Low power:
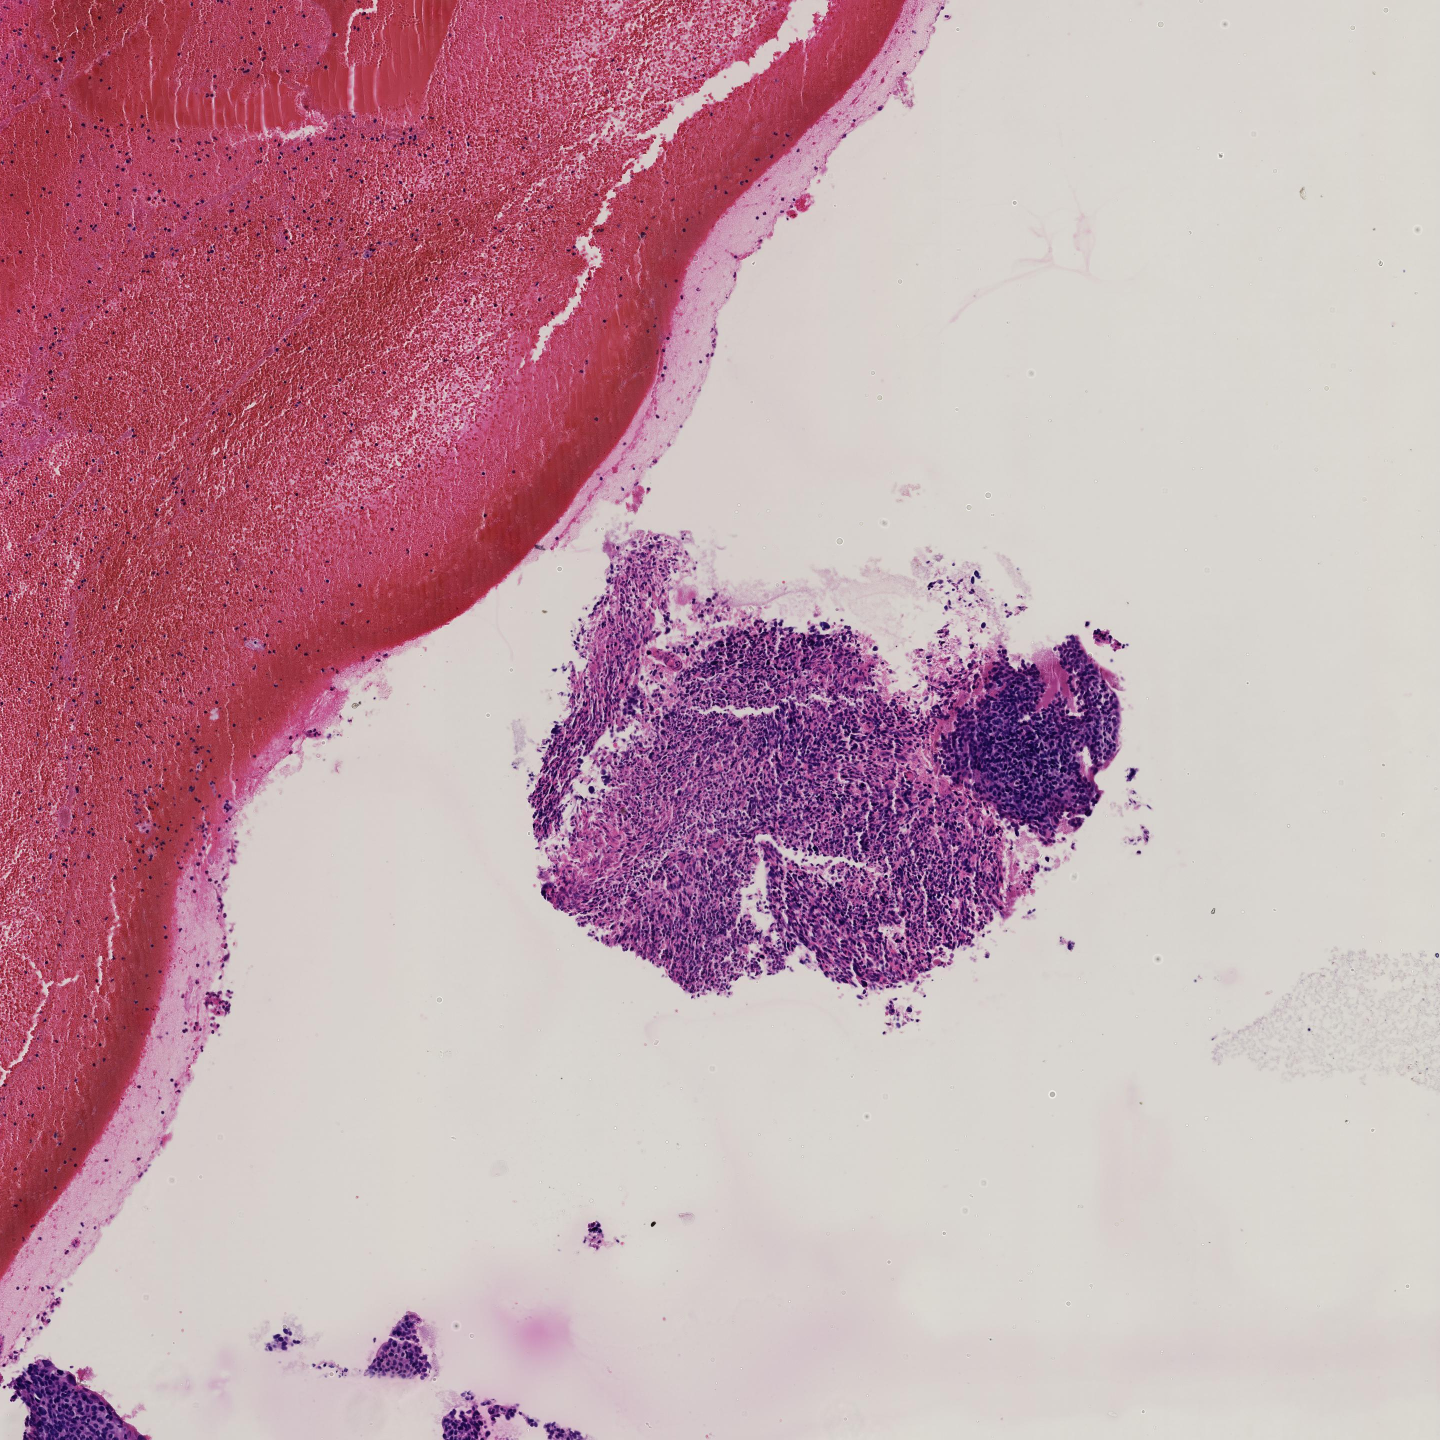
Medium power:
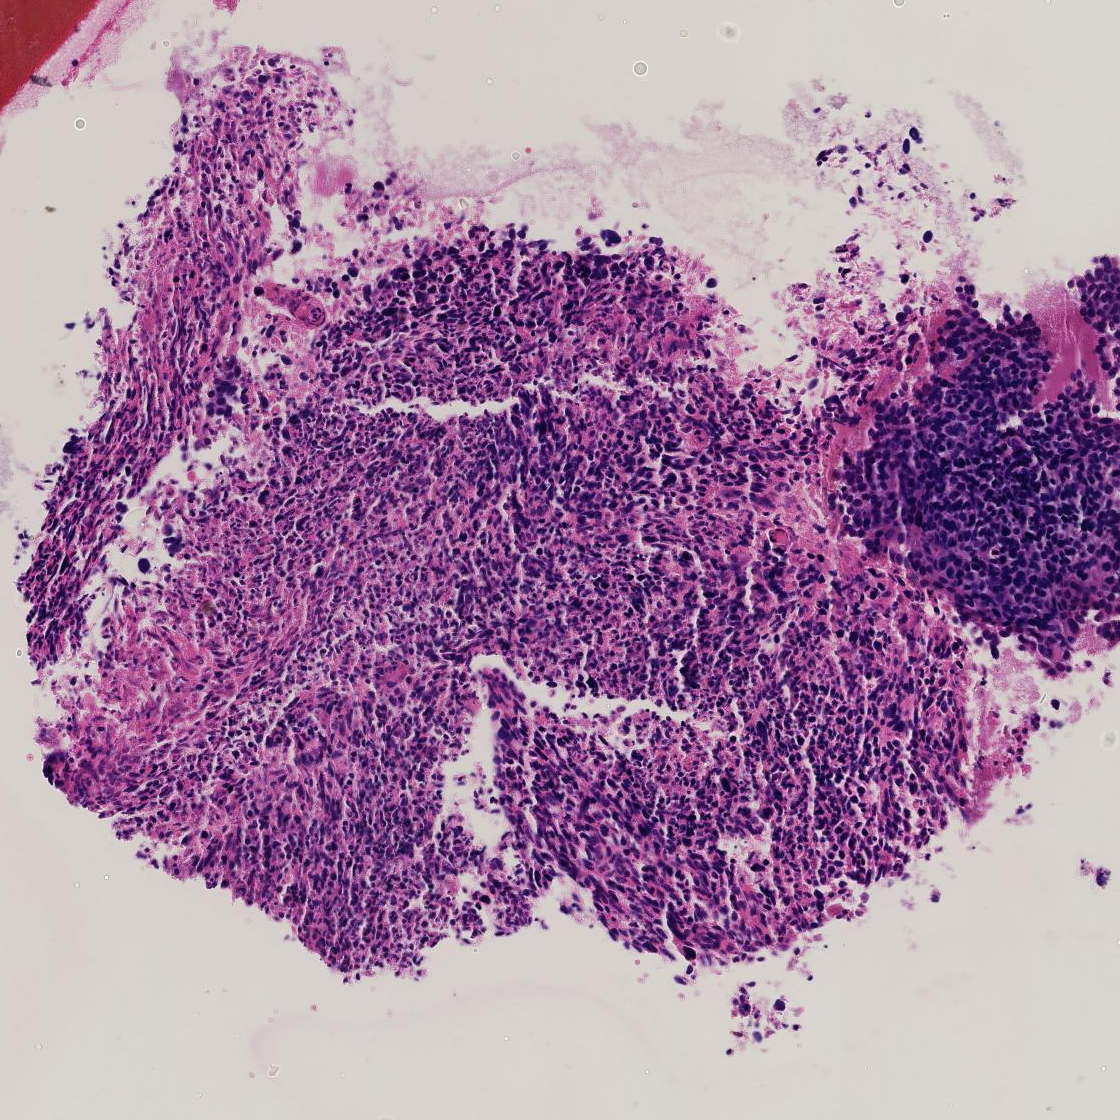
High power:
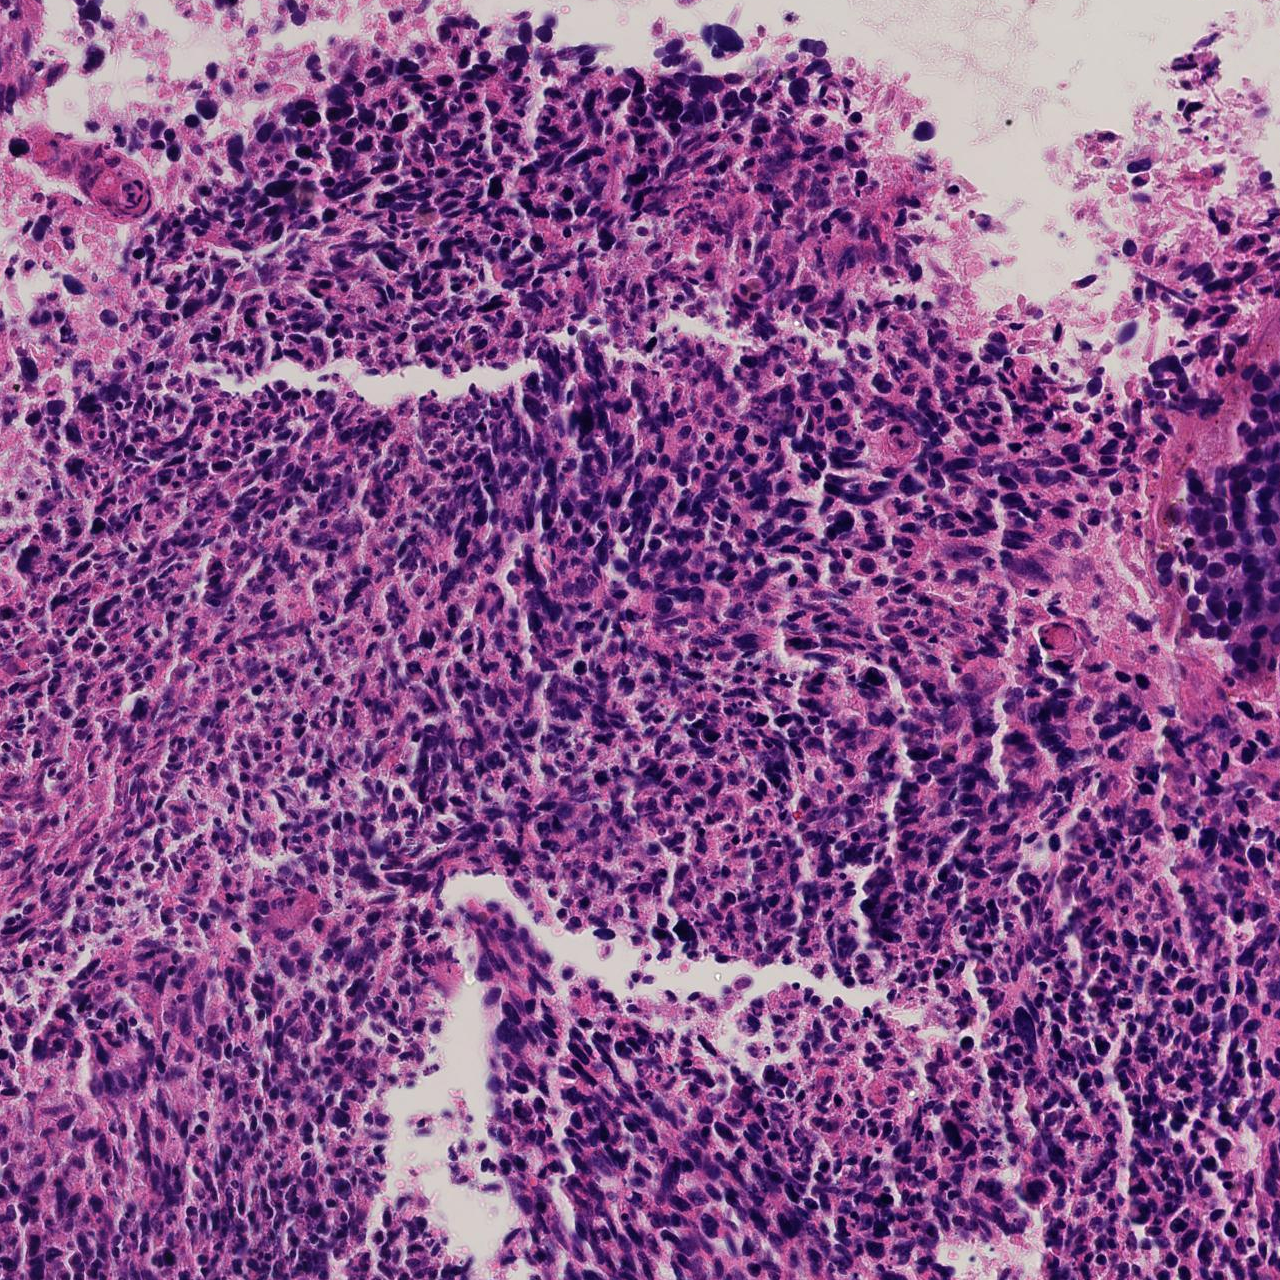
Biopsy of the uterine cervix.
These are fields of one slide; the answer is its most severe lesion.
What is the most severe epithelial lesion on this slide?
Invasive squamous carcinoma.